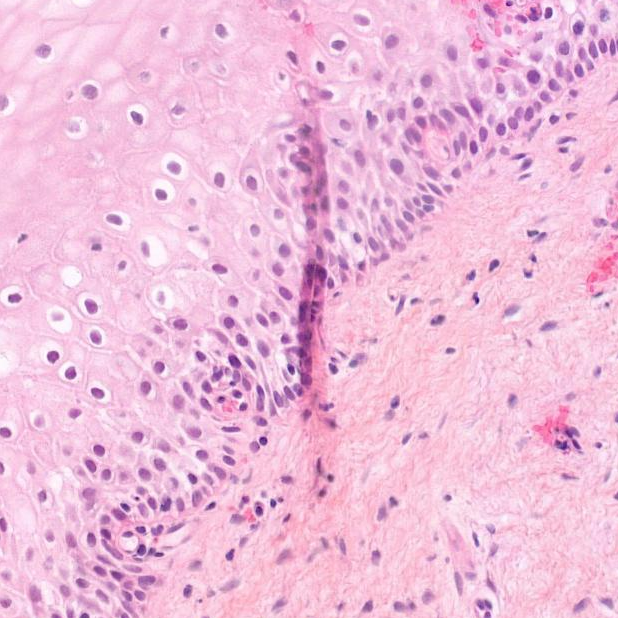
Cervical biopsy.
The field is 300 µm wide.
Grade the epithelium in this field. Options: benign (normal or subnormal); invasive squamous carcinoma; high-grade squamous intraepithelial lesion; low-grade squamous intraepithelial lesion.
Benign (normal or subnormal).